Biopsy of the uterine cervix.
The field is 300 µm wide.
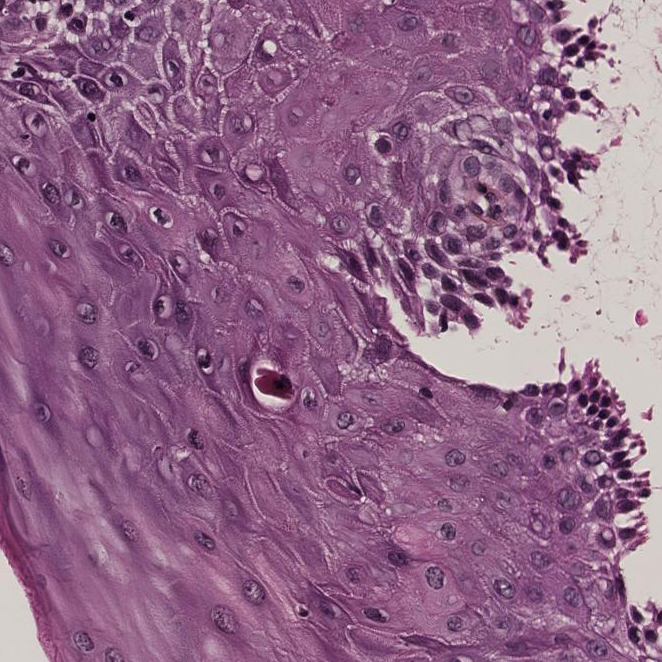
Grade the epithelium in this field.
Benign (normal or subnormal).